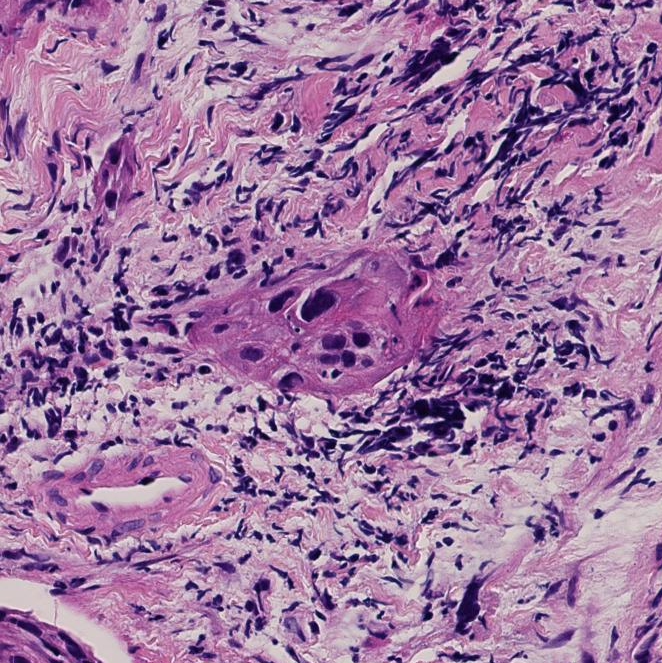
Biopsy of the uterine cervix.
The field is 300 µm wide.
Invasive cancer (squamous carcinoma).